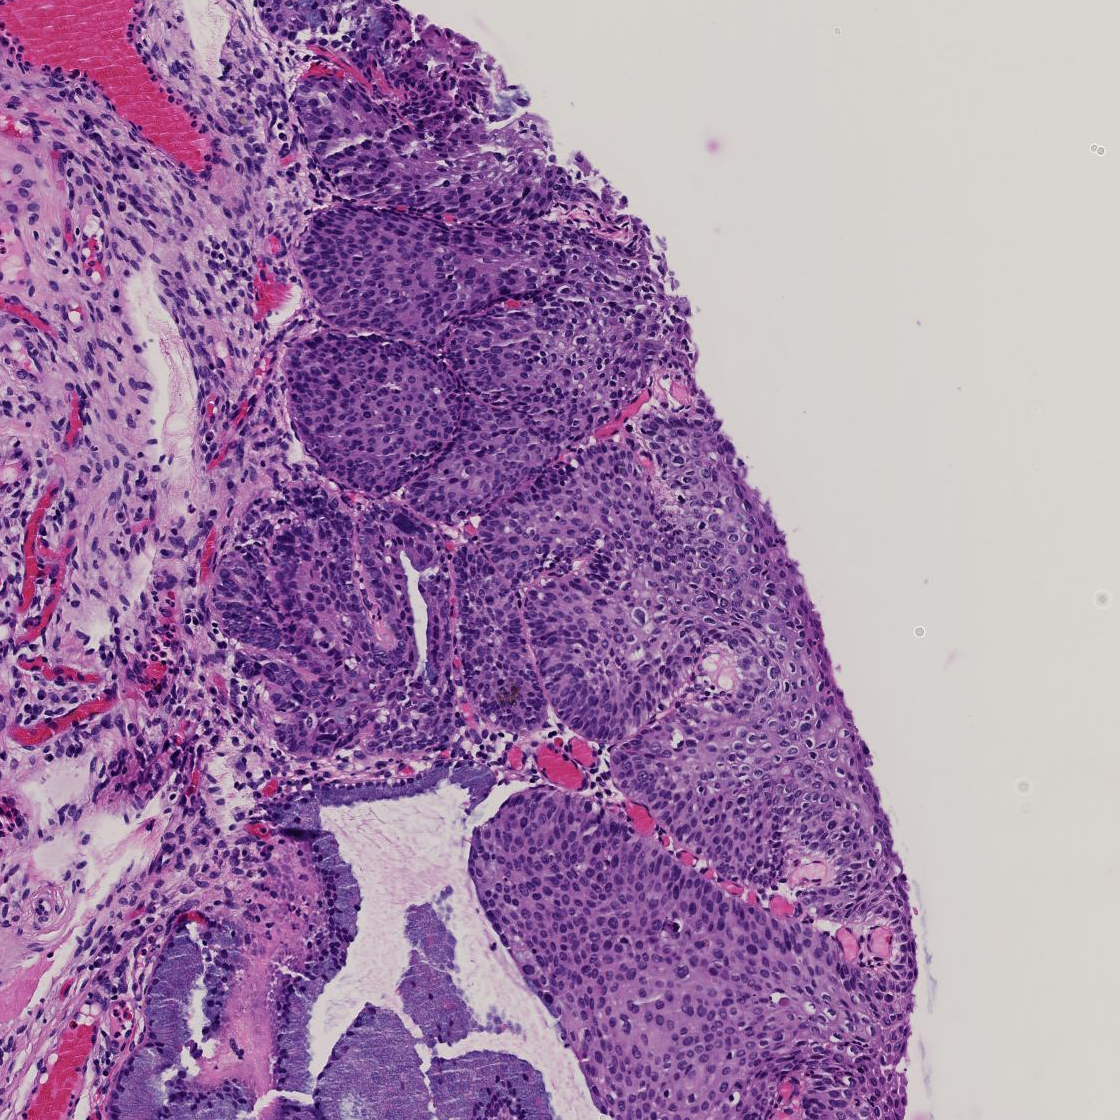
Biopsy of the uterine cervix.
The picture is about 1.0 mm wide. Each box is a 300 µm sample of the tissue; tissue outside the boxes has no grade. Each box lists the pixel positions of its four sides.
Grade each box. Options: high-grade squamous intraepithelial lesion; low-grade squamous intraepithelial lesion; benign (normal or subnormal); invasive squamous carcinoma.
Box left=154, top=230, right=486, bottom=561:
High-grade squamous intraepithelial lesion.
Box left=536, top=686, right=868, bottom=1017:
High-grade squamous intraepithelial lesion.